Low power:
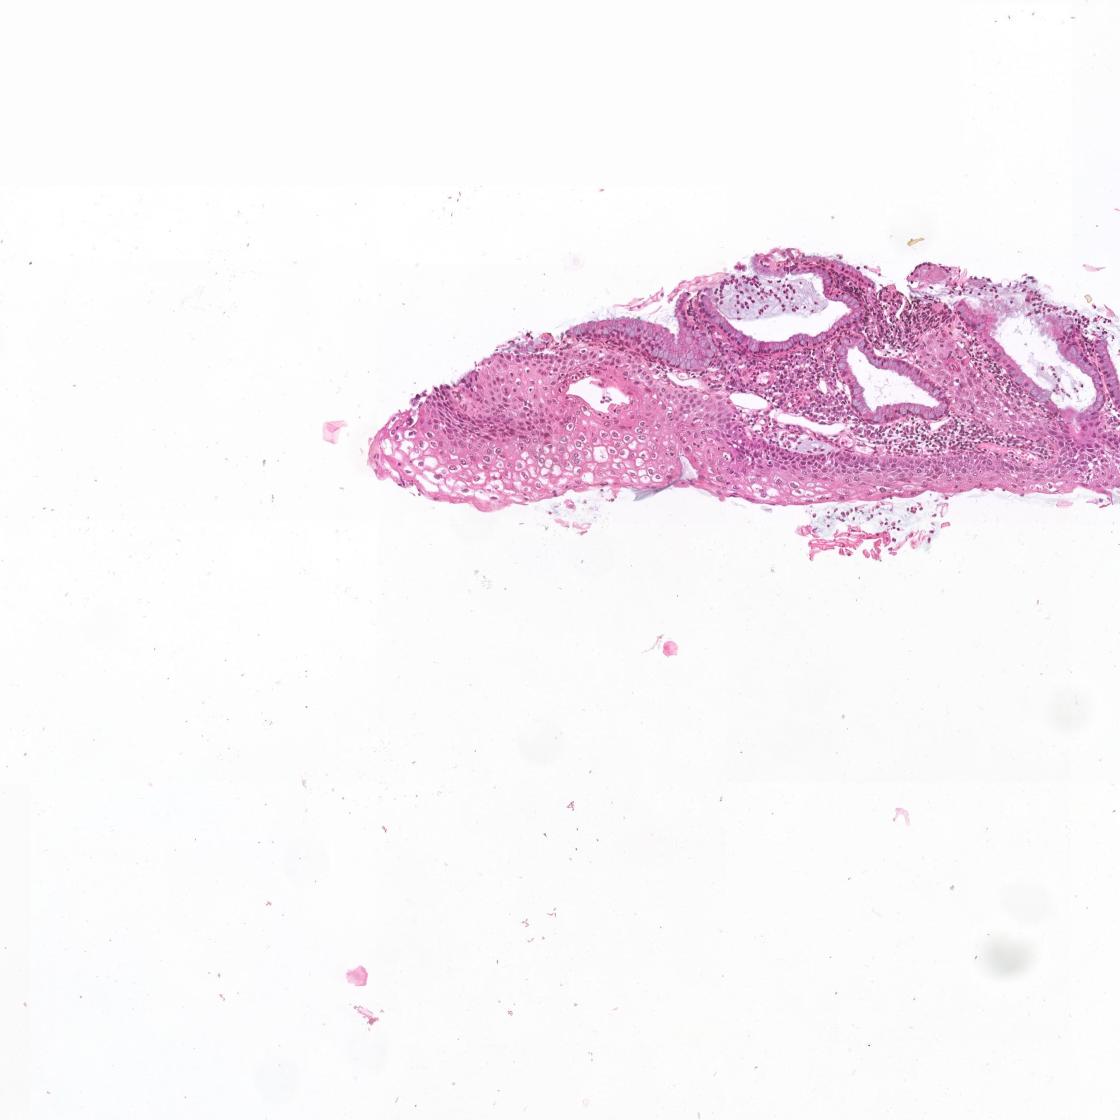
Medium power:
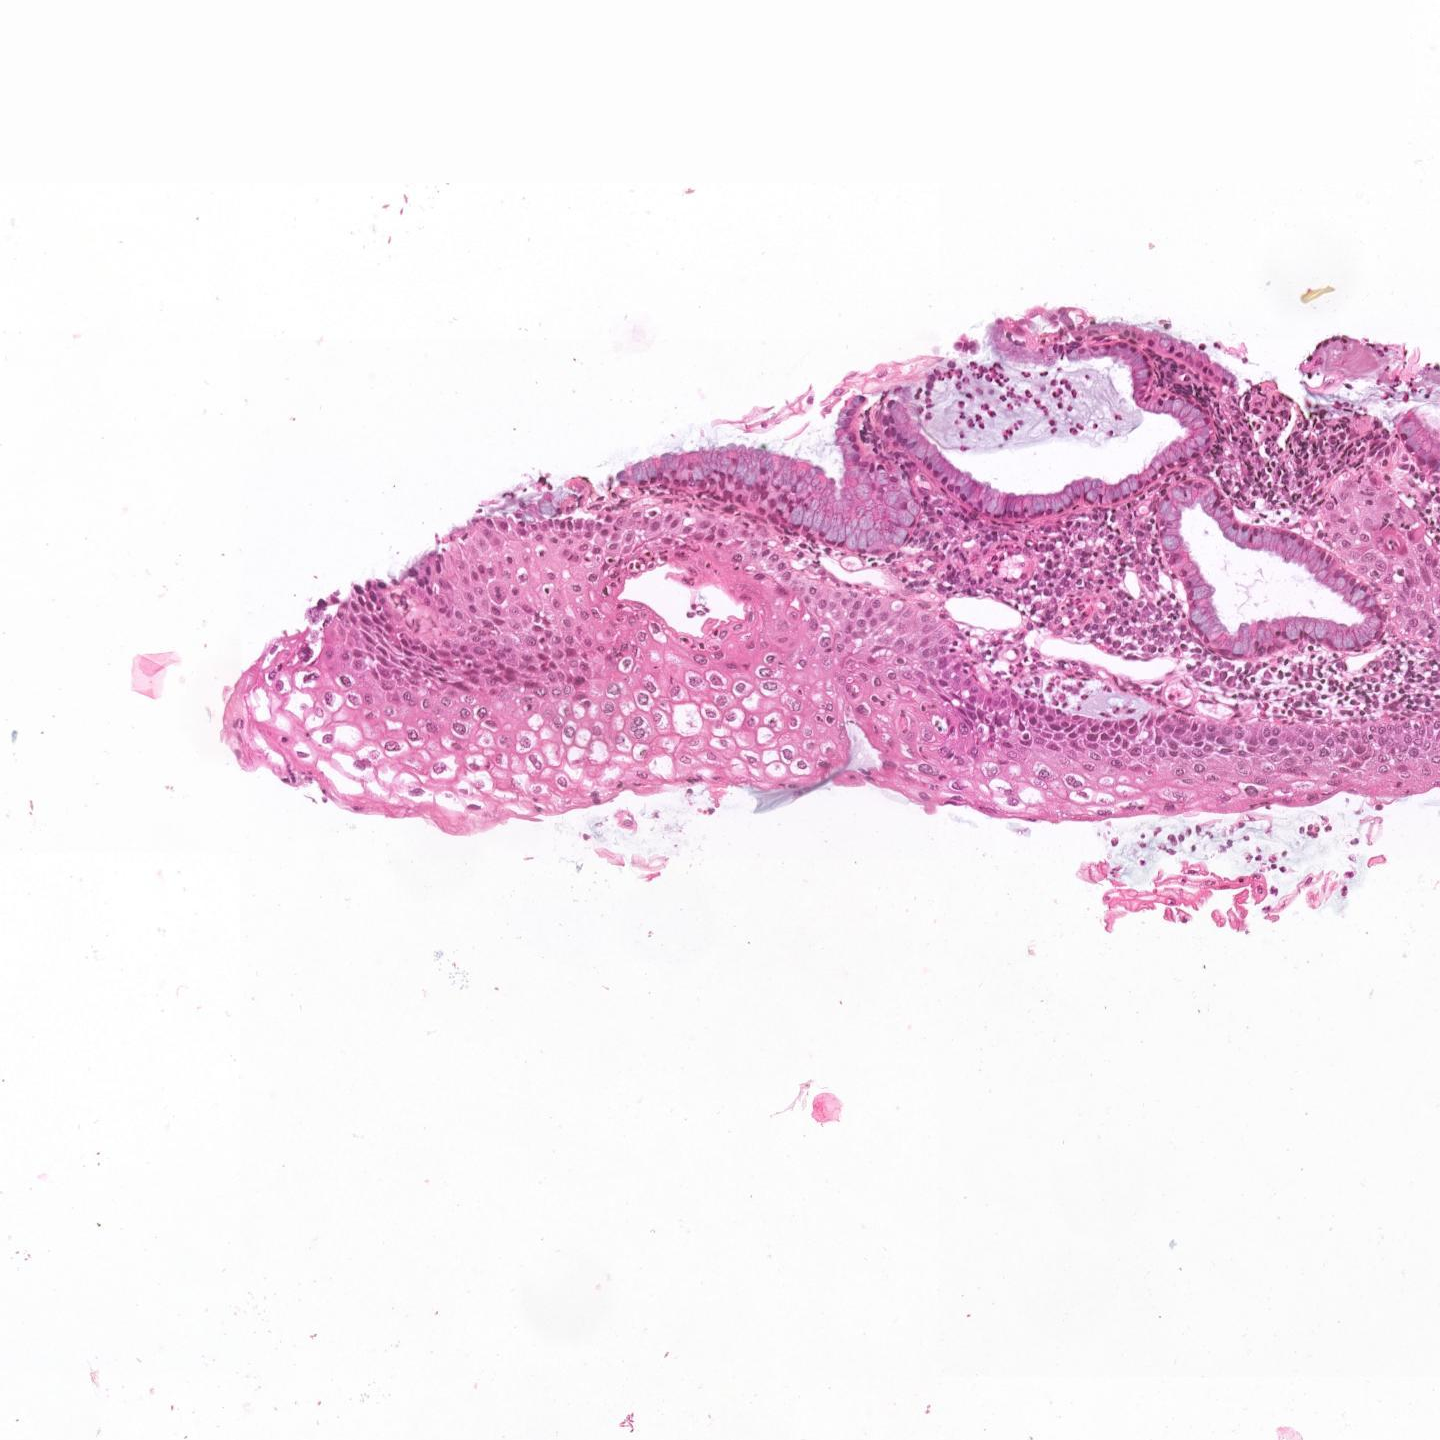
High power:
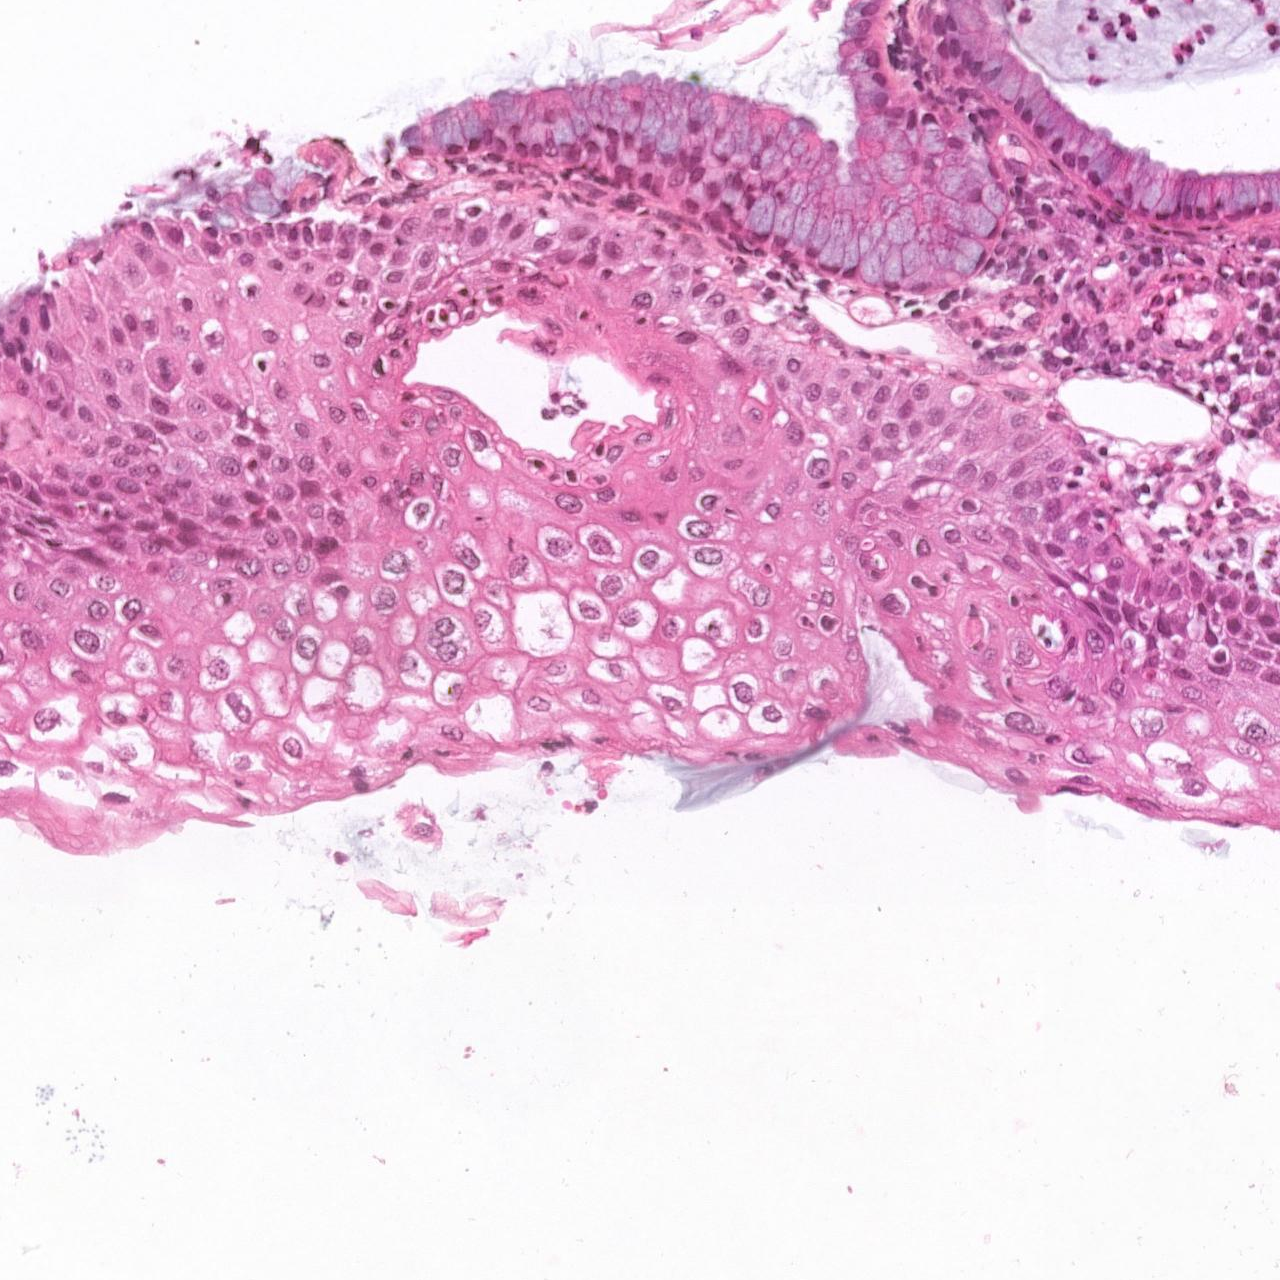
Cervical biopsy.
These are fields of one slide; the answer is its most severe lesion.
LSIL (low-grade squamous intraepithelial lesion).